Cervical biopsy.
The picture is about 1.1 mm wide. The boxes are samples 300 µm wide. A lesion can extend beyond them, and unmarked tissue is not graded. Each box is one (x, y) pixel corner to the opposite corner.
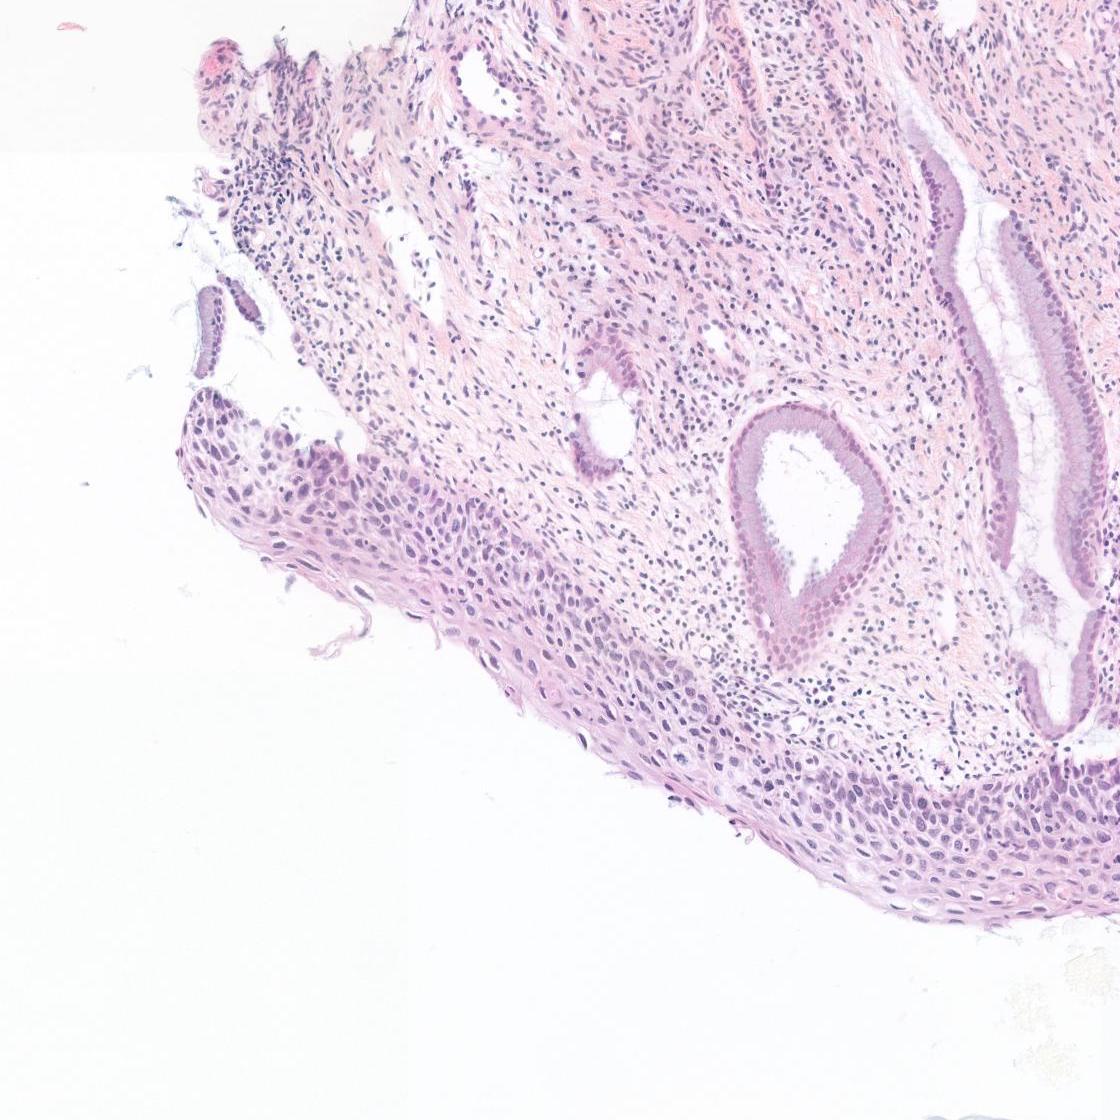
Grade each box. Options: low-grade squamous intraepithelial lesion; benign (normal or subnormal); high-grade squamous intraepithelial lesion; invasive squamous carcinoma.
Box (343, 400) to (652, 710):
High-grade squamous intraepithelial lesion.
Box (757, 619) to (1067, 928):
High-grade squamous intraepithelial lesion.